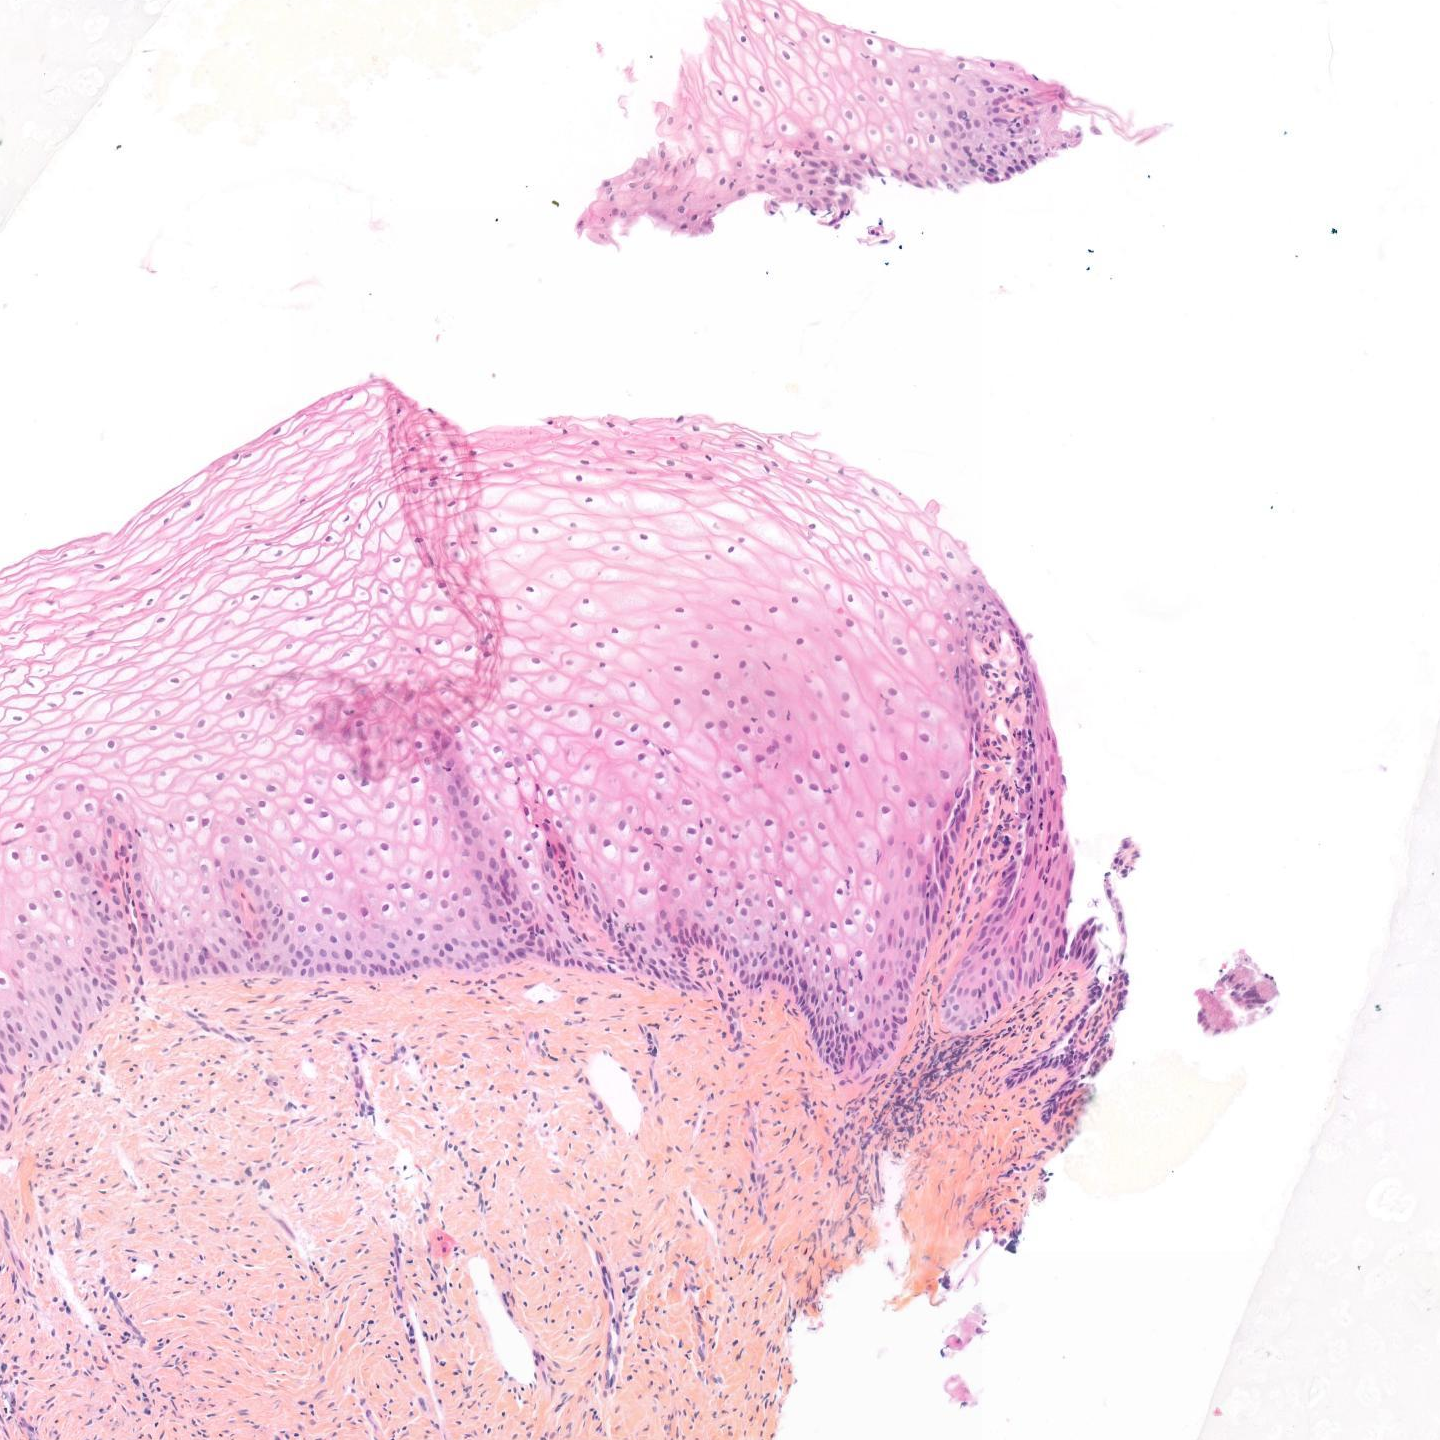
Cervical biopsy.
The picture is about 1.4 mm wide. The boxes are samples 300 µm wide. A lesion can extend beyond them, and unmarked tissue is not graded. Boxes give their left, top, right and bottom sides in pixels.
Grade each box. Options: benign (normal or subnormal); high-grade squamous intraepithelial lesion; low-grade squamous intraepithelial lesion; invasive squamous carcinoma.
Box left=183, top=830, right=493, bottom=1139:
Benign (normal or subnormal).
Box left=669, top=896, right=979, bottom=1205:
Benign (normal or subnormal).